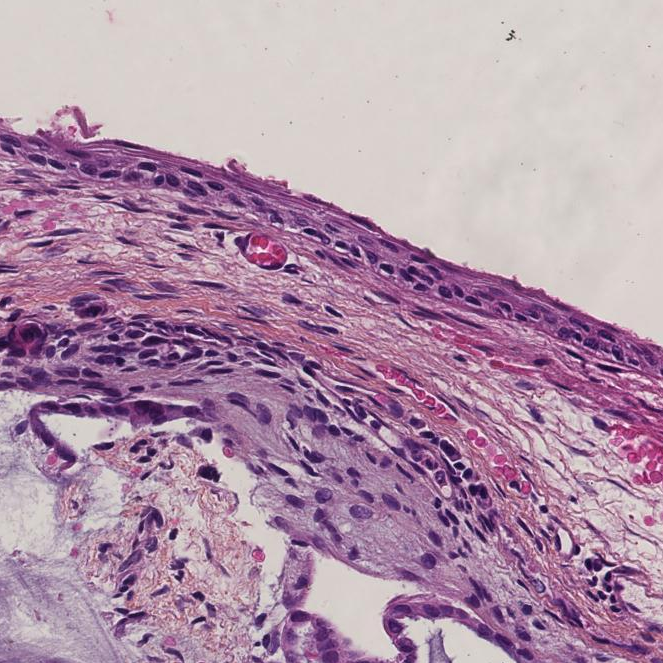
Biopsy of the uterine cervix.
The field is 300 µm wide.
Benign (normal or subnormal).